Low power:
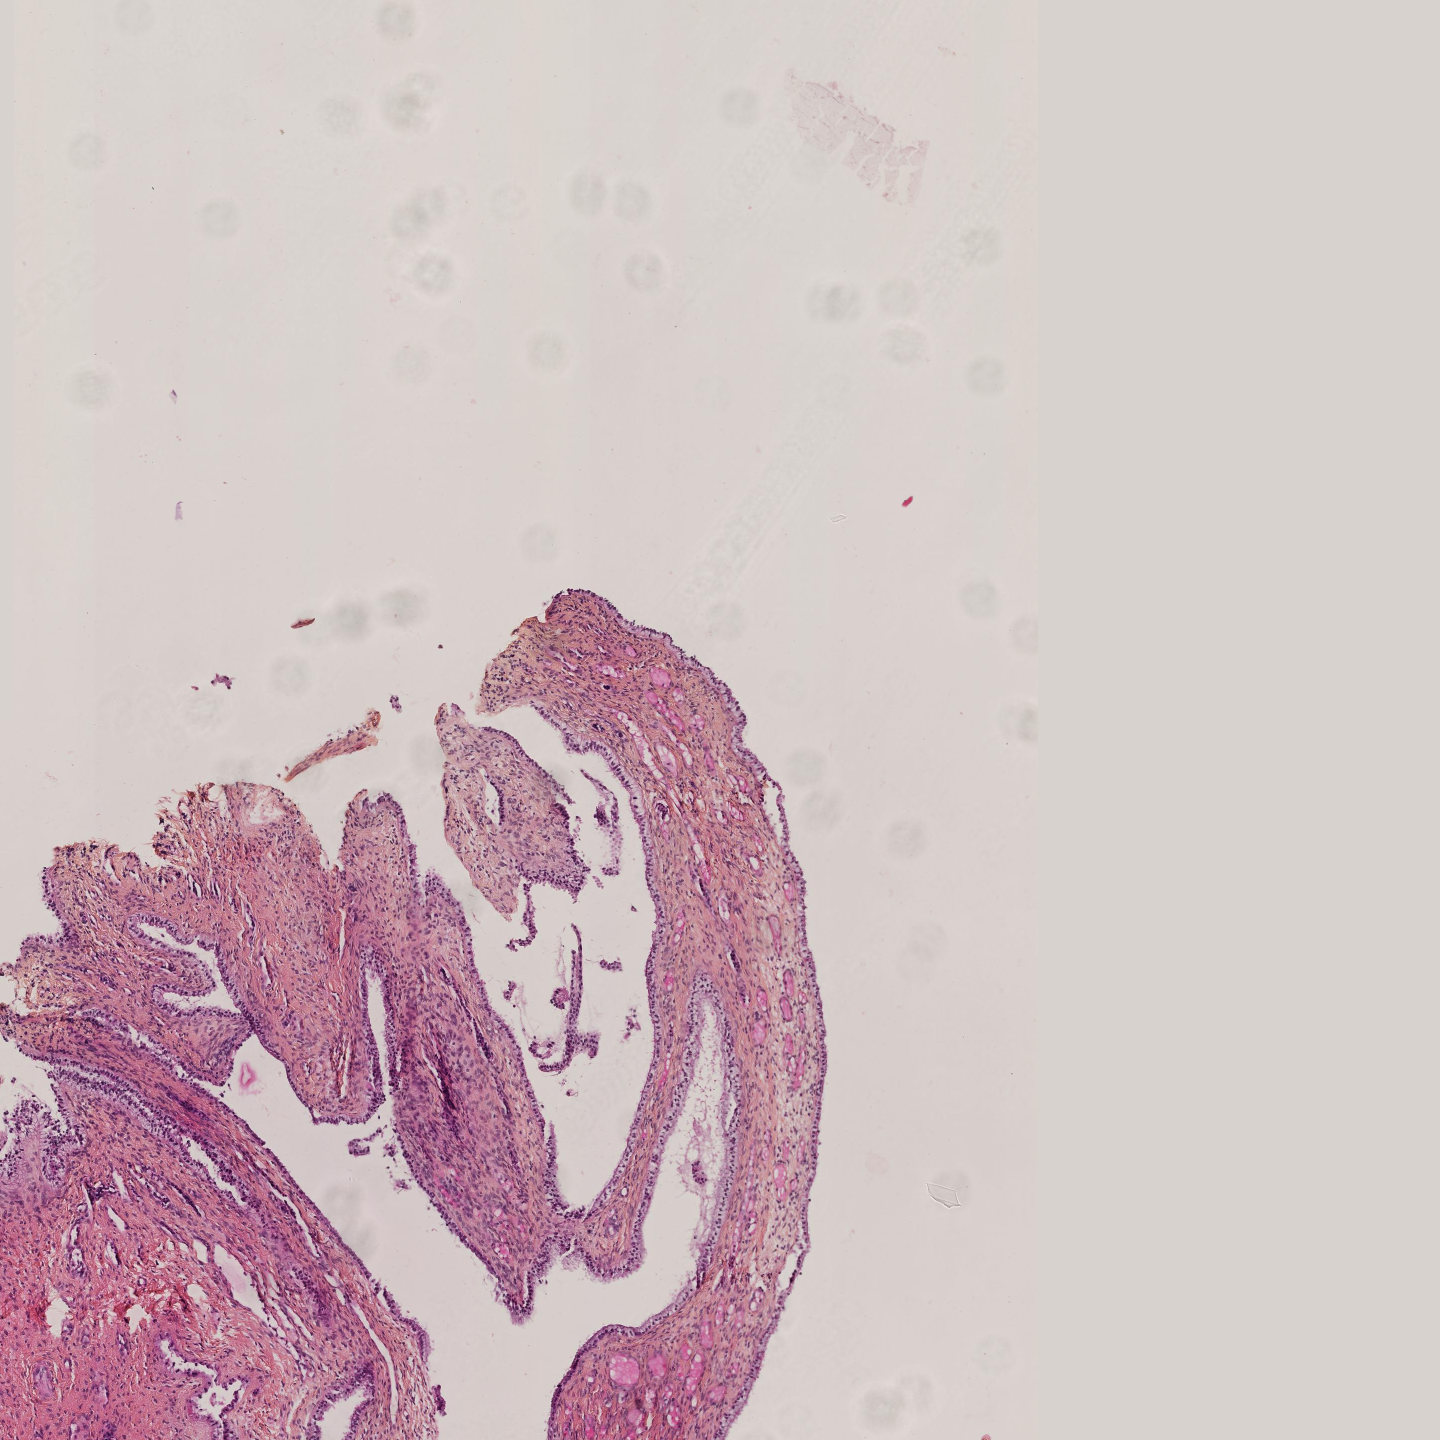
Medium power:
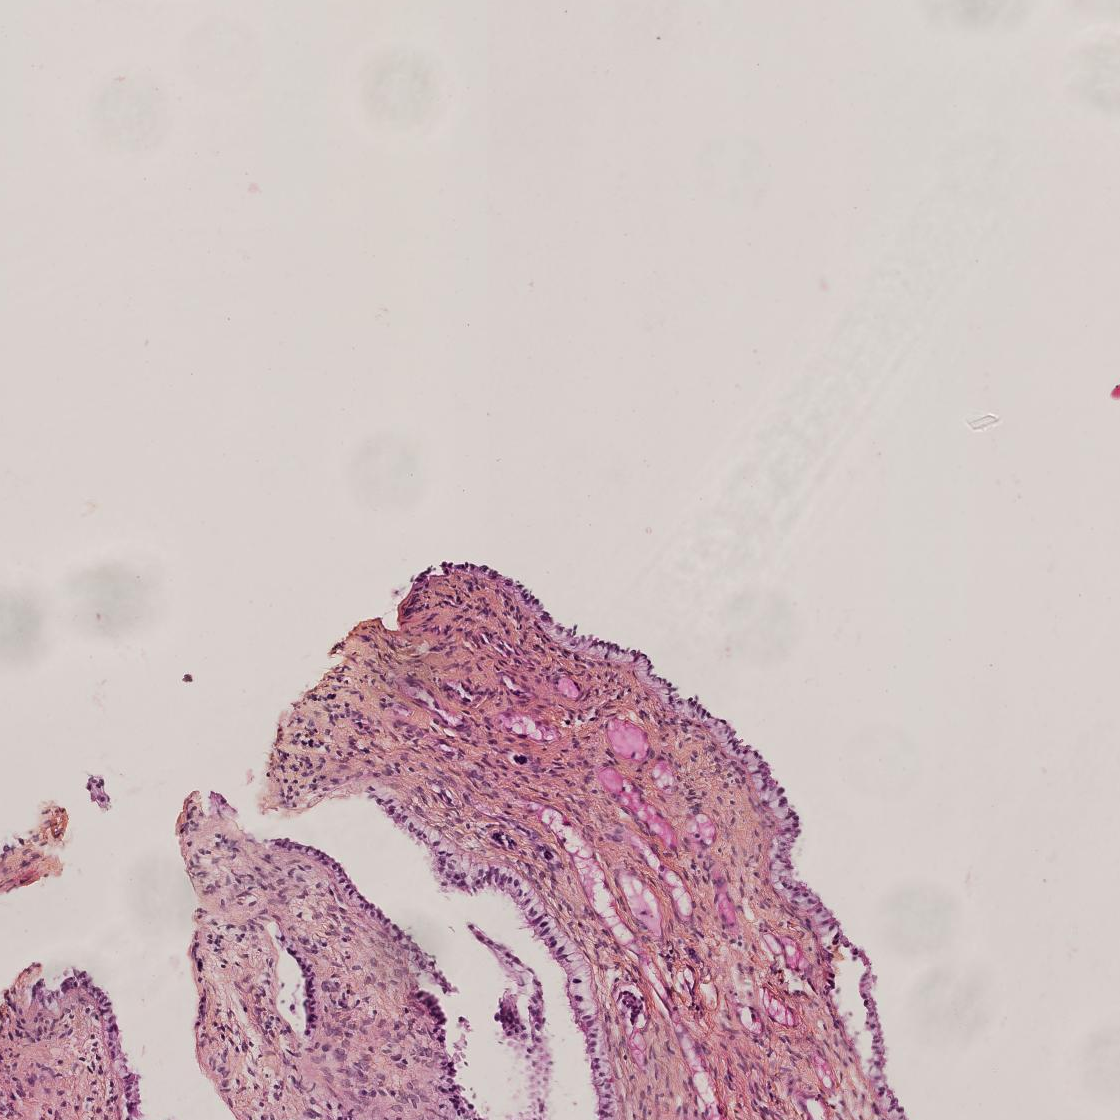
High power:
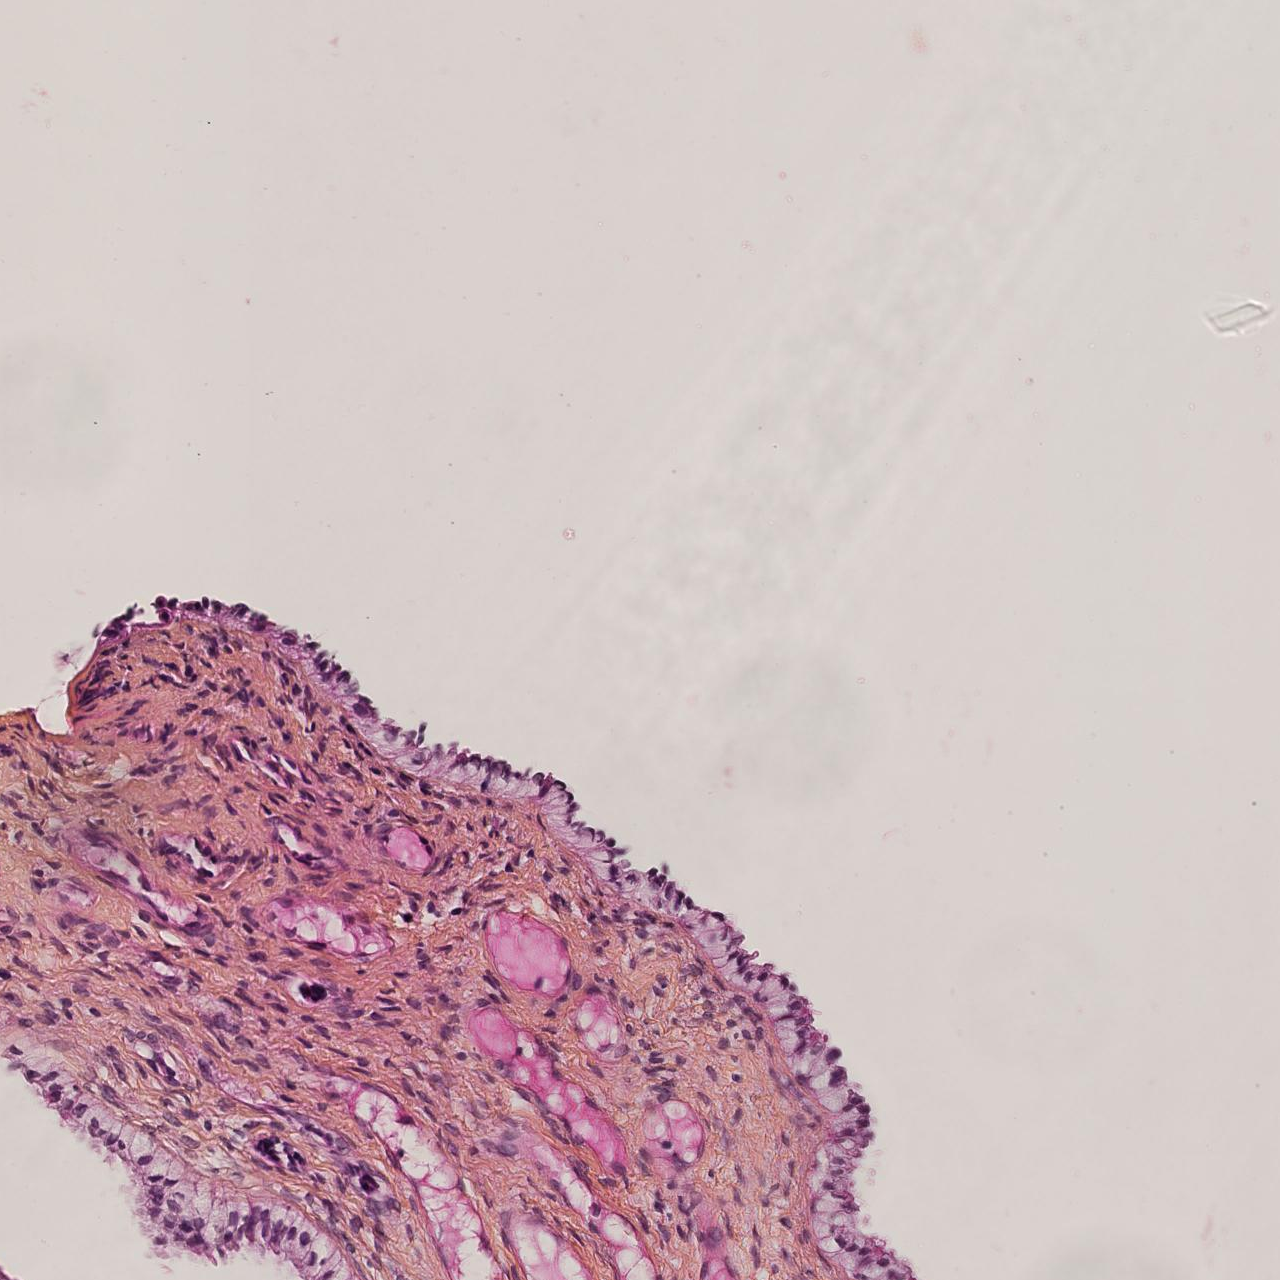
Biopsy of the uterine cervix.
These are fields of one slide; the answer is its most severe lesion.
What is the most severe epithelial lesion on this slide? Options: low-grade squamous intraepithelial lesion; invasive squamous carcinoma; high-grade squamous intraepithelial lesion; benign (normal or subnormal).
Benign (normal or subnormal).